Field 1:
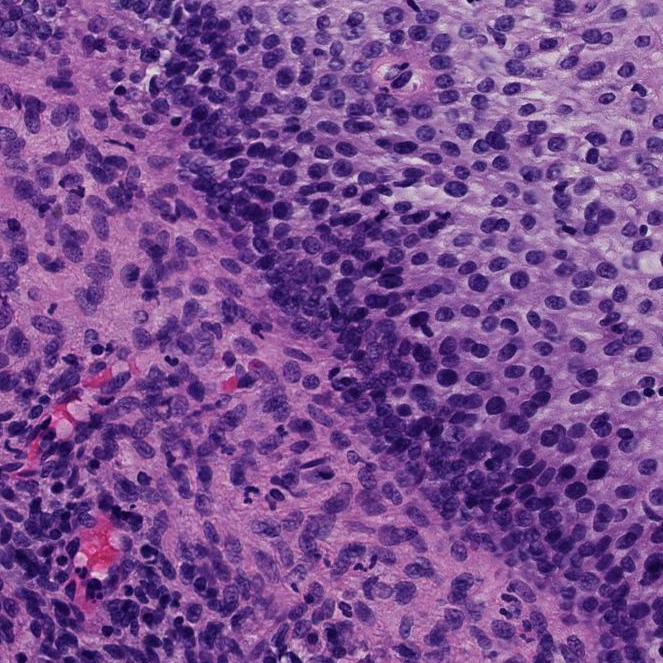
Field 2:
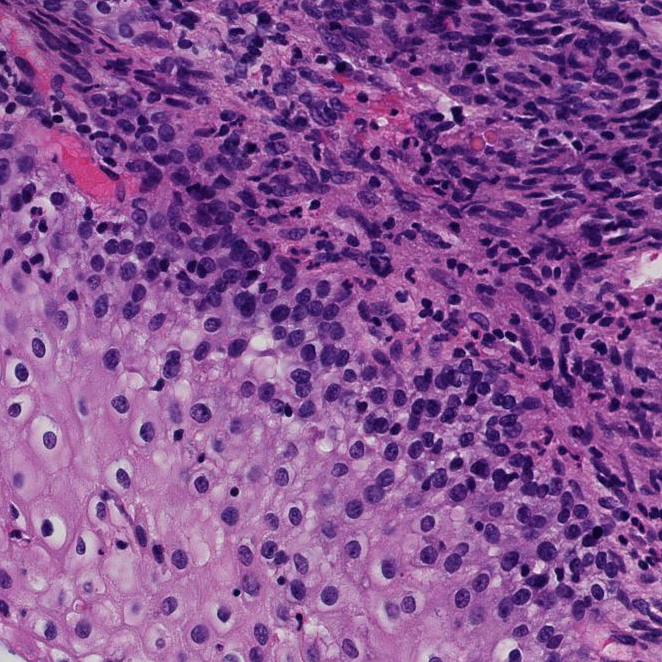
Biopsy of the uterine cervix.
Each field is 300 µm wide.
Field 1: benign (normal or subnormal).
Field 2: benign (normal or subnormal).